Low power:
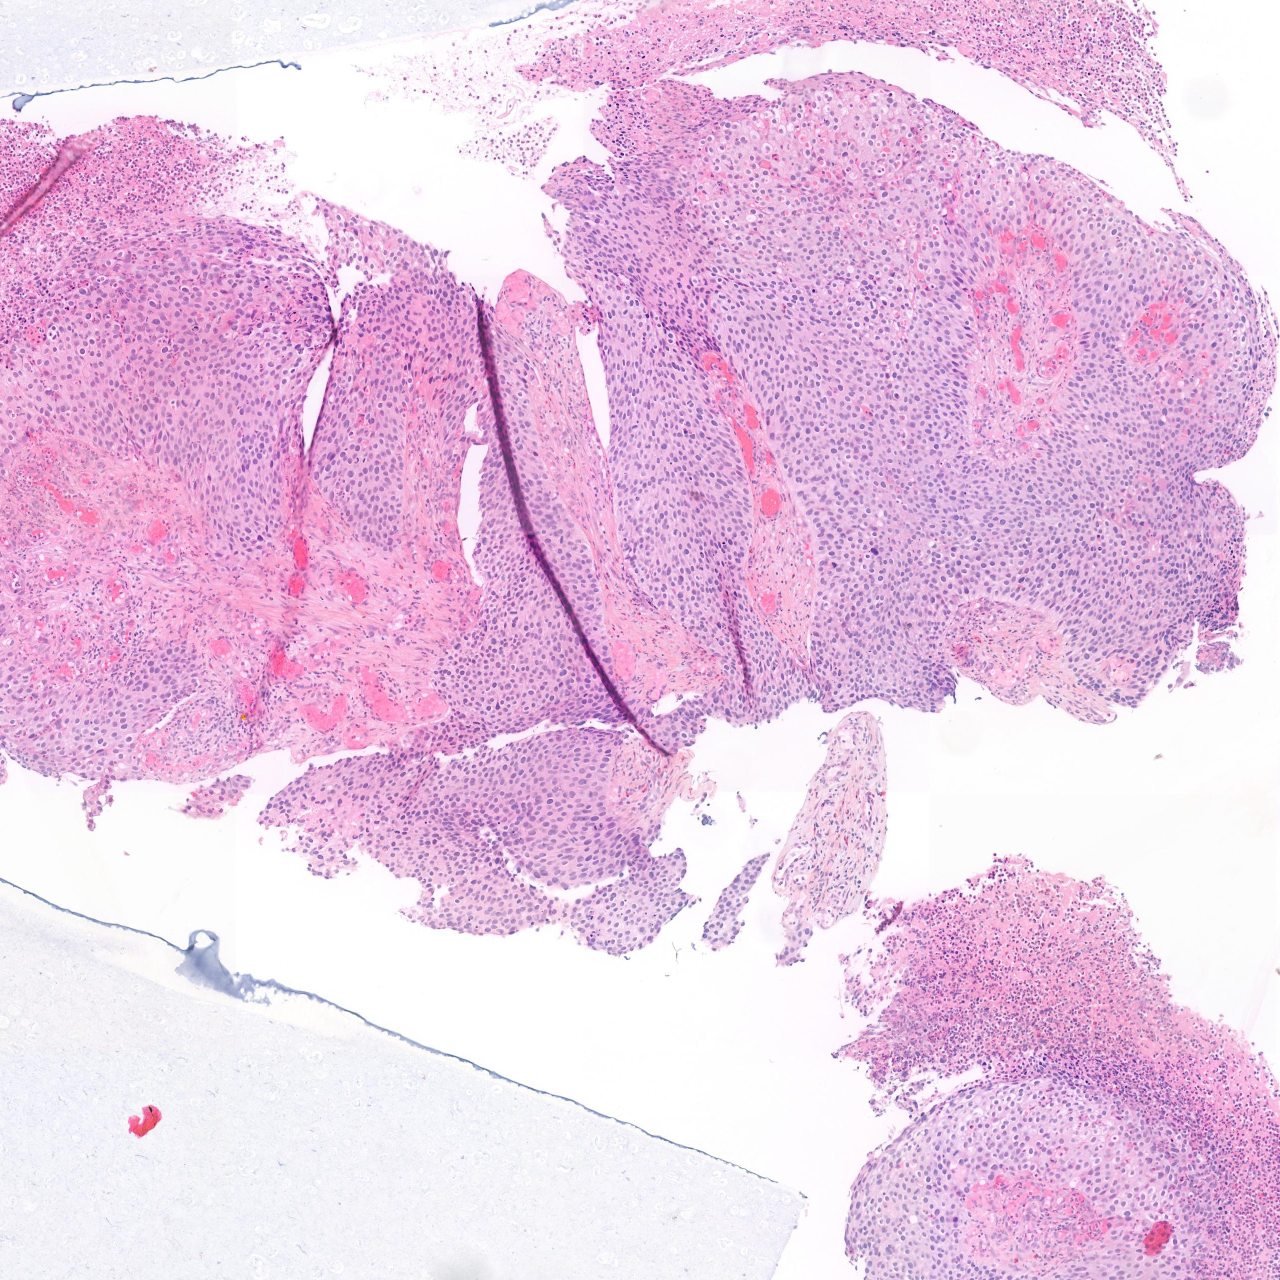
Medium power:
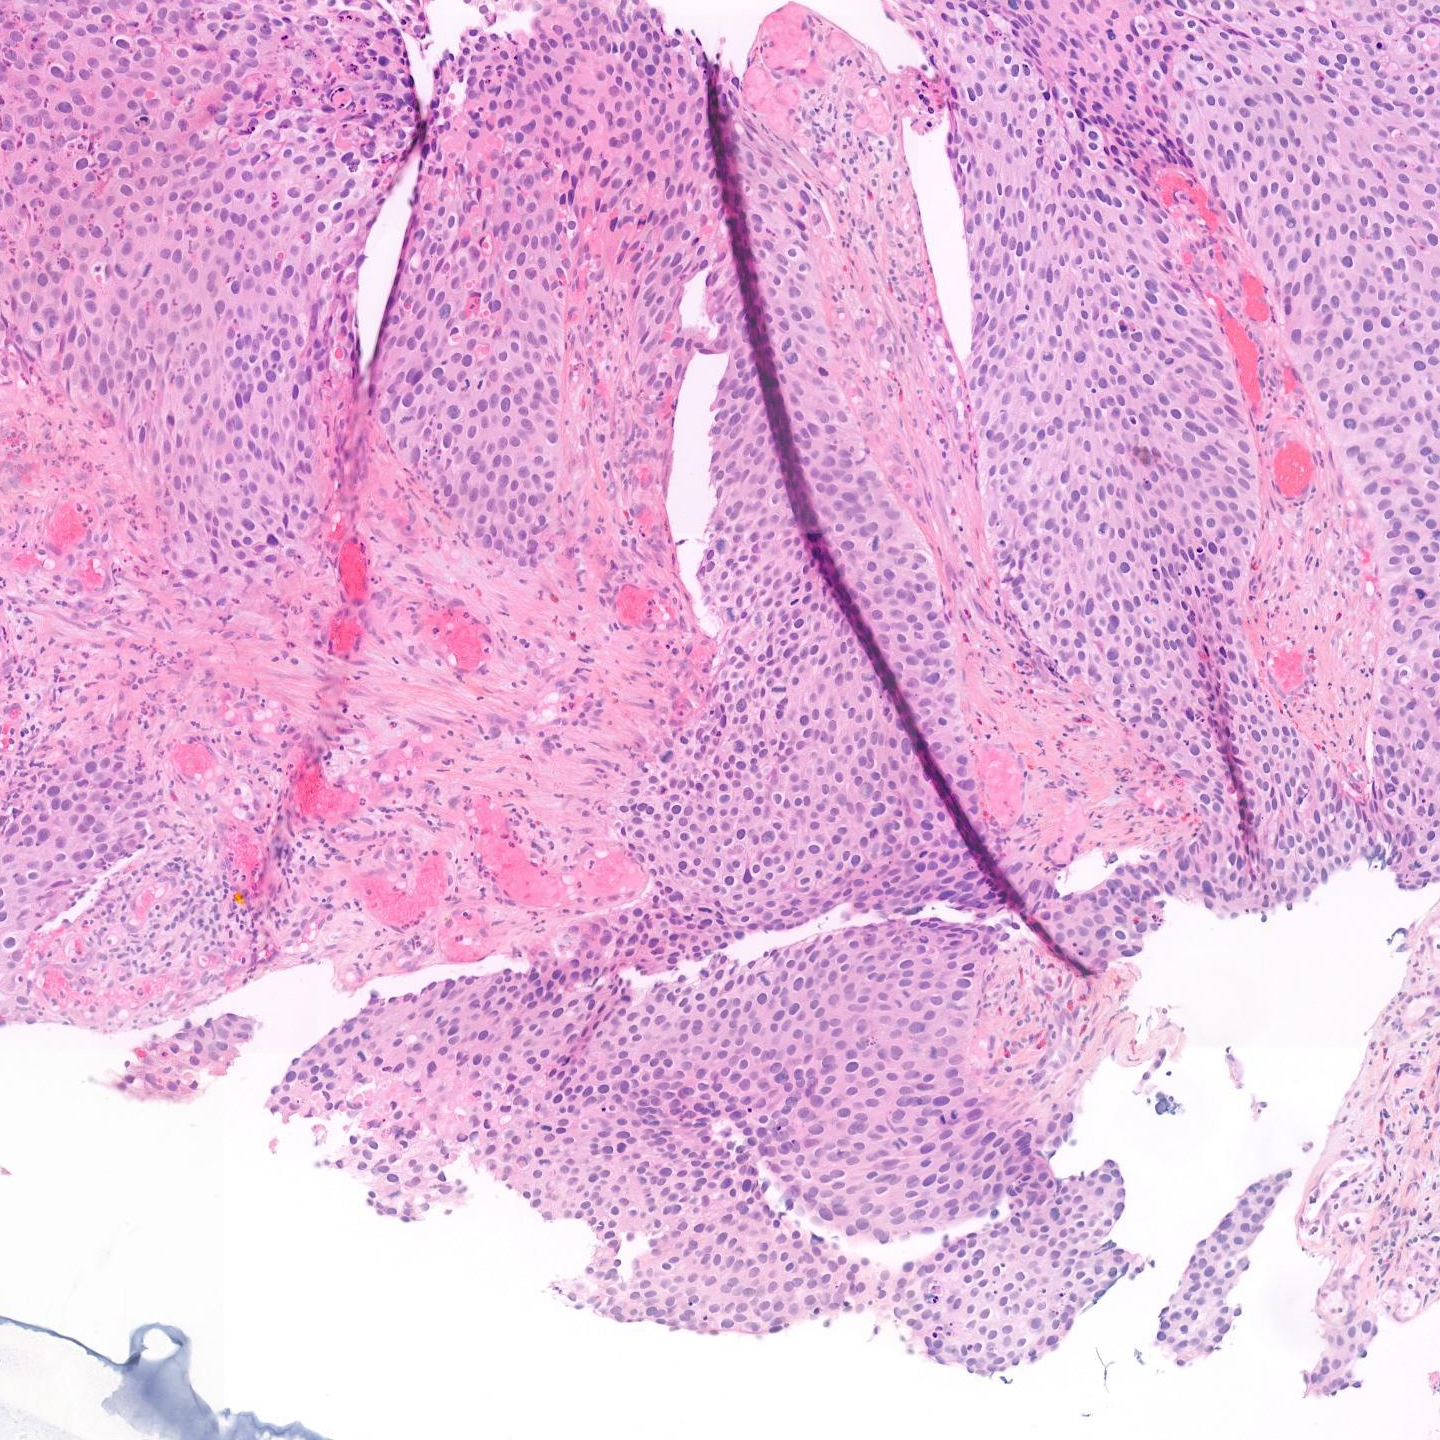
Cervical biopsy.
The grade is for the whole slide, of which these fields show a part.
HSIL (high-grade squamous intraepithelial lesion).